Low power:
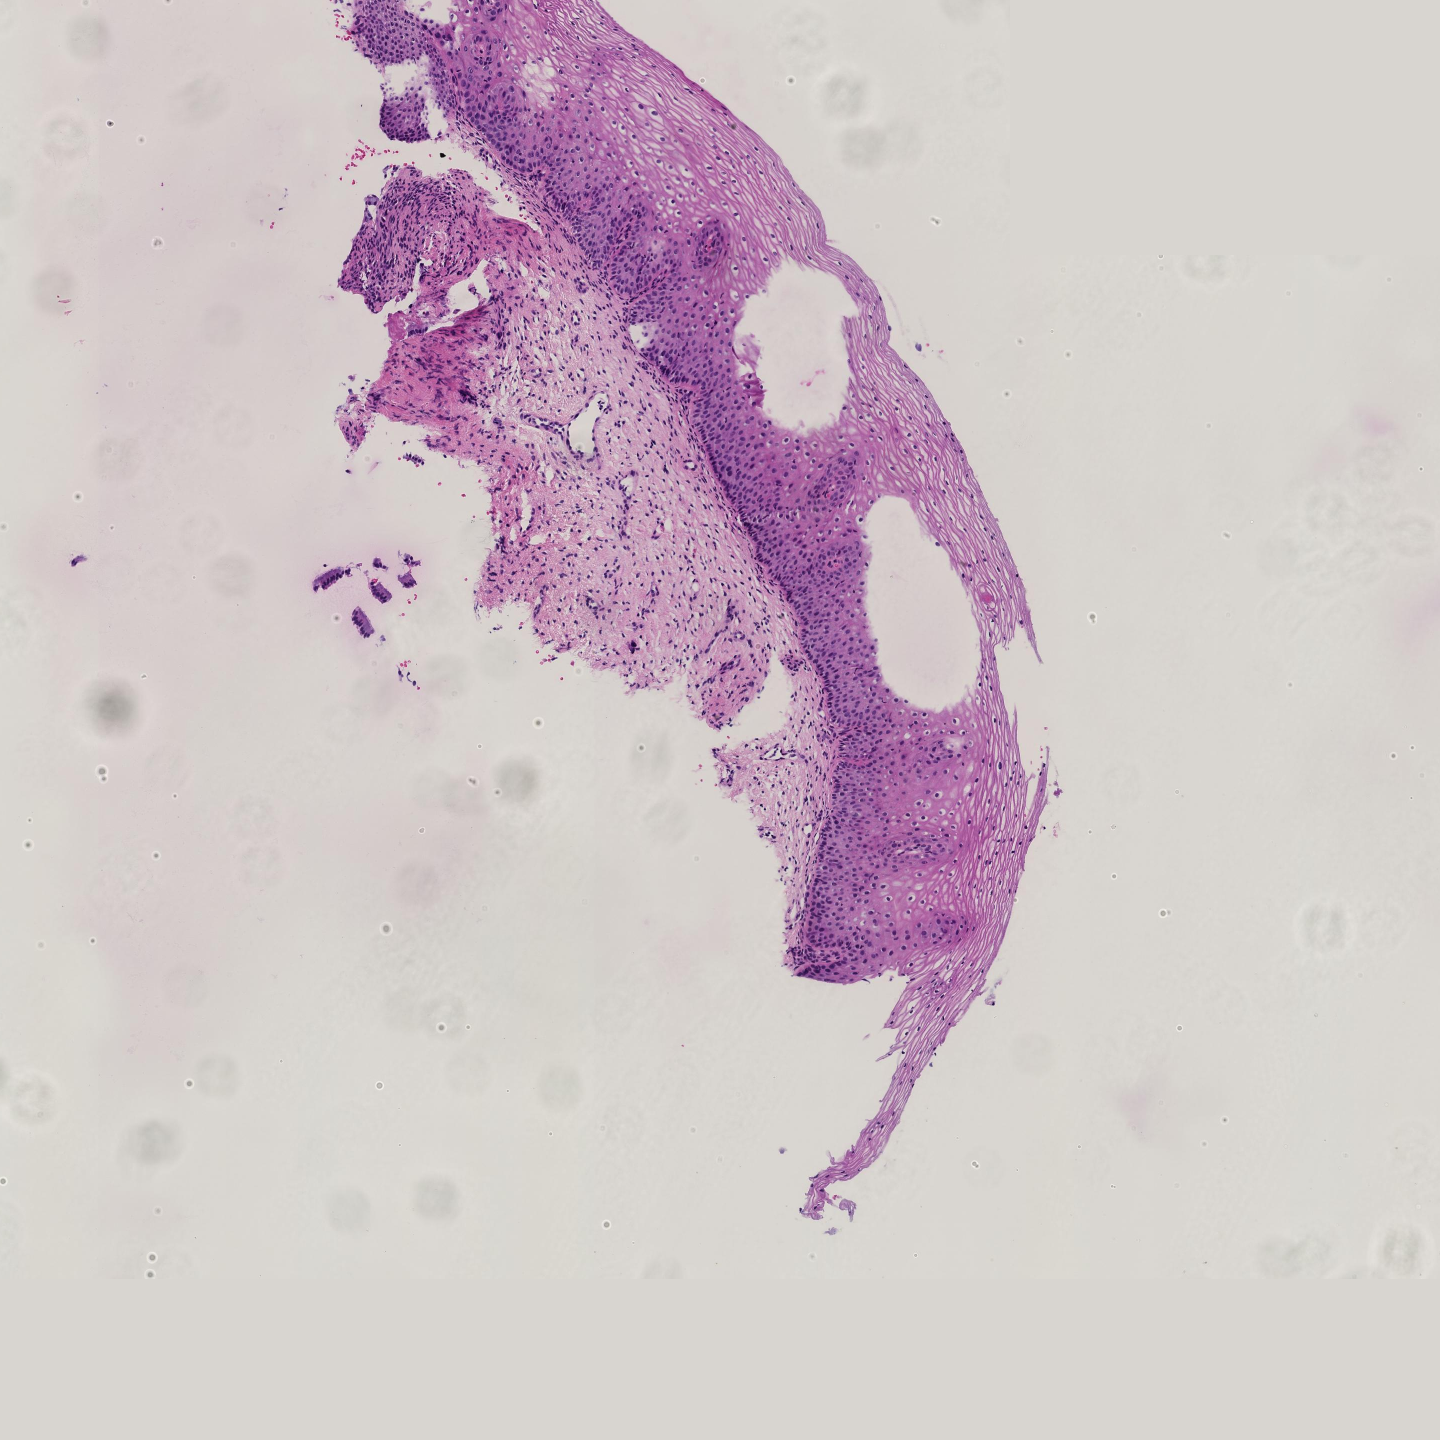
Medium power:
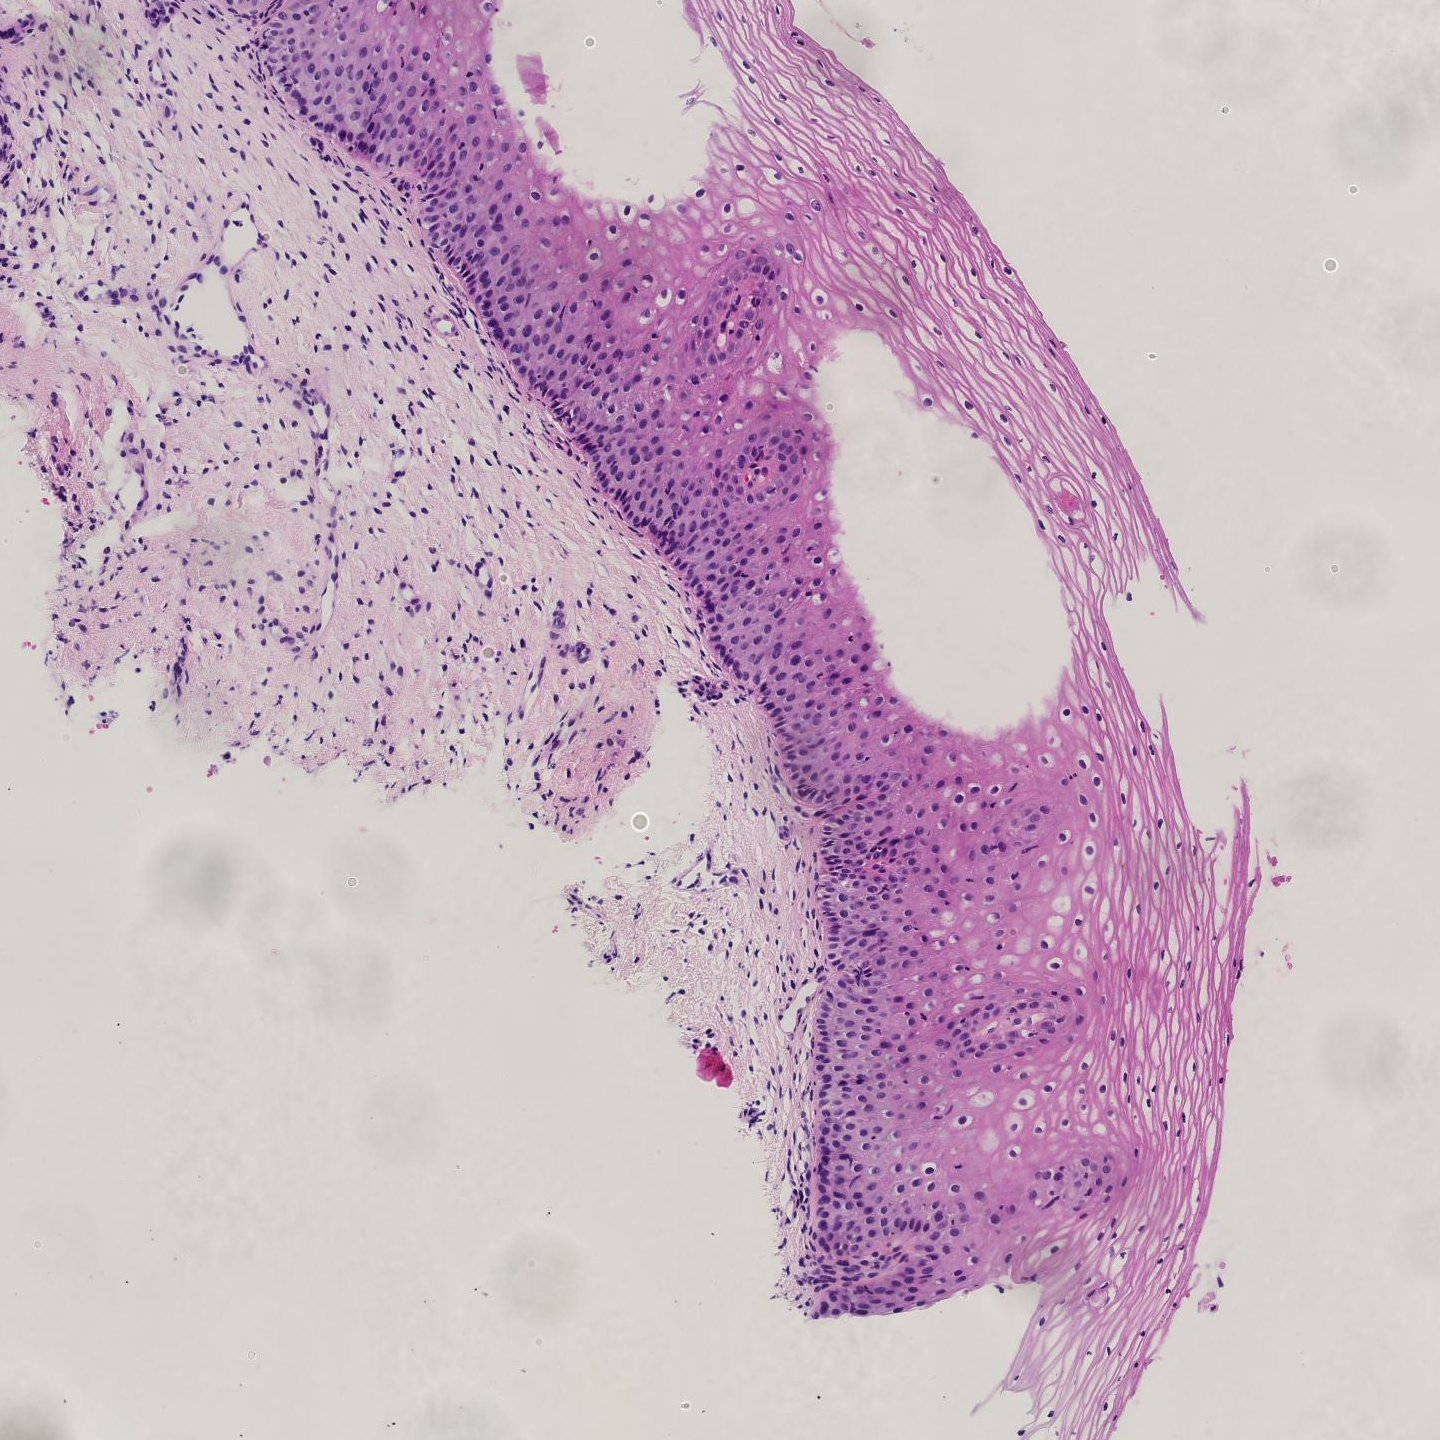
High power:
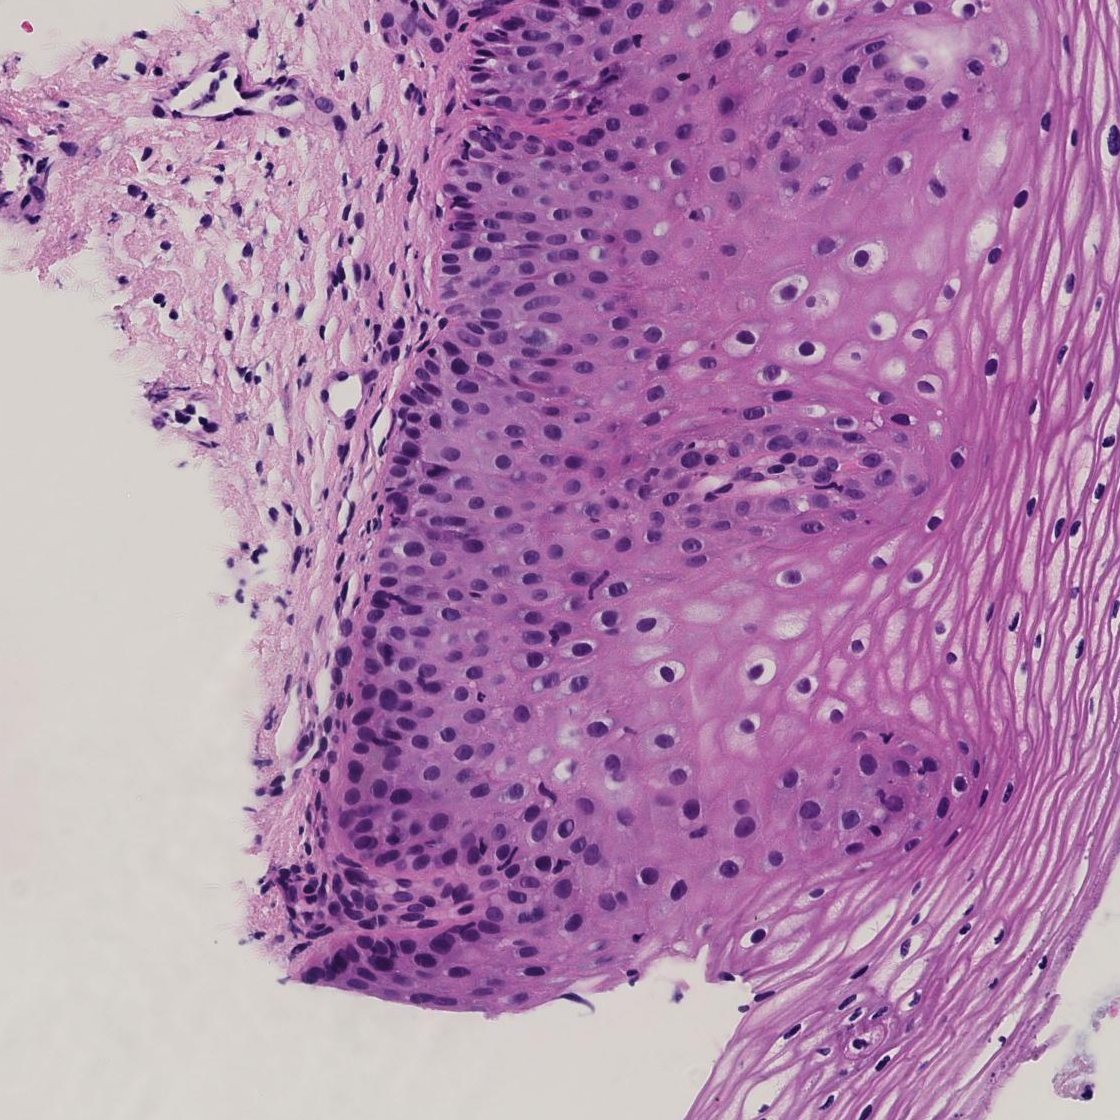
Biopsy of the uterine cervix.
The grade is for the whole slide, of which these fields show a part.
Slide grade: benign.